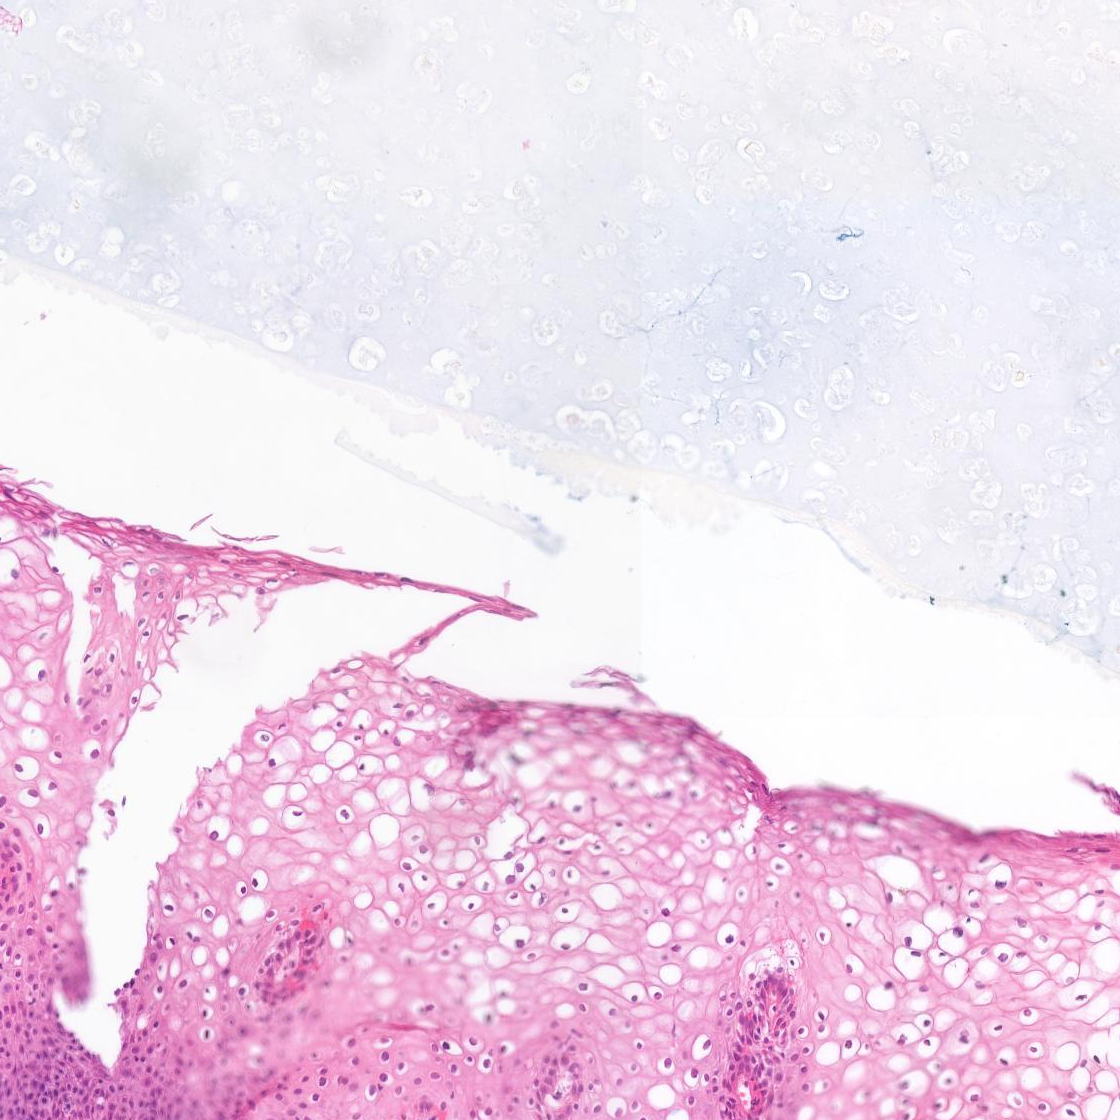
Cervical biopsy.
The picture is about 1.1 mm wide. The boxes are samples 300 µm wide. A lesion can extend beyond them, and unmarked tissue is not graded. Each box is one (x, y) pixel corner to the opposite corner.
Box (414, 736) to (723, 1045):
LSIL (low-grade squamous intraepithelial lesion).